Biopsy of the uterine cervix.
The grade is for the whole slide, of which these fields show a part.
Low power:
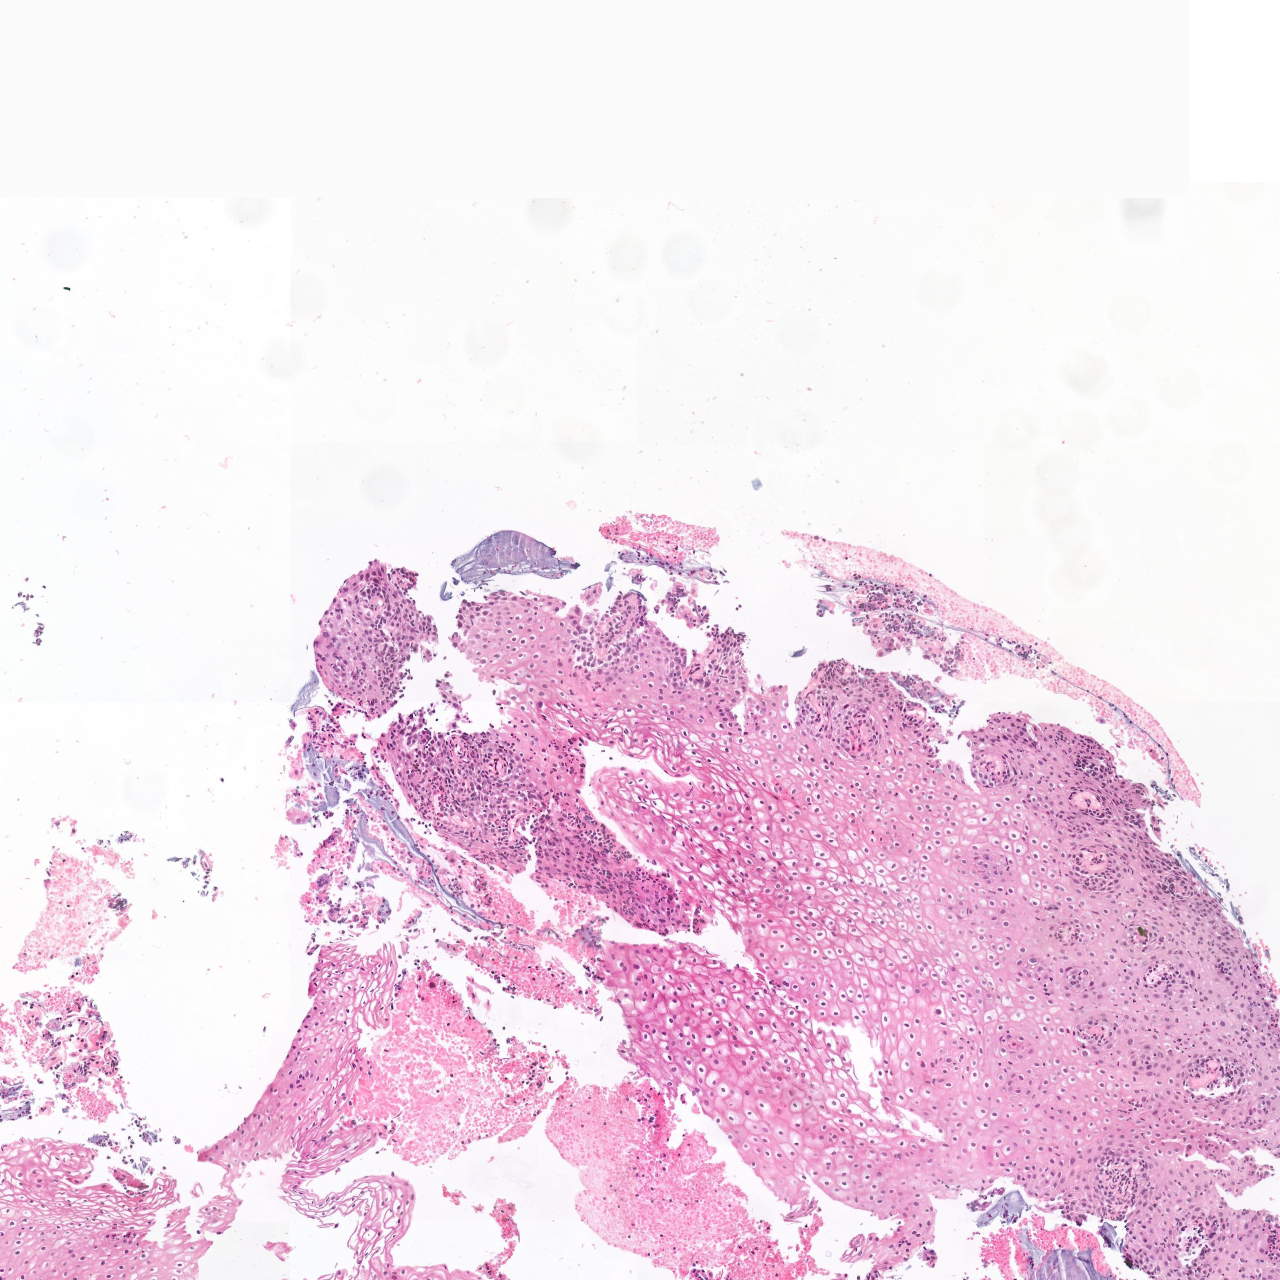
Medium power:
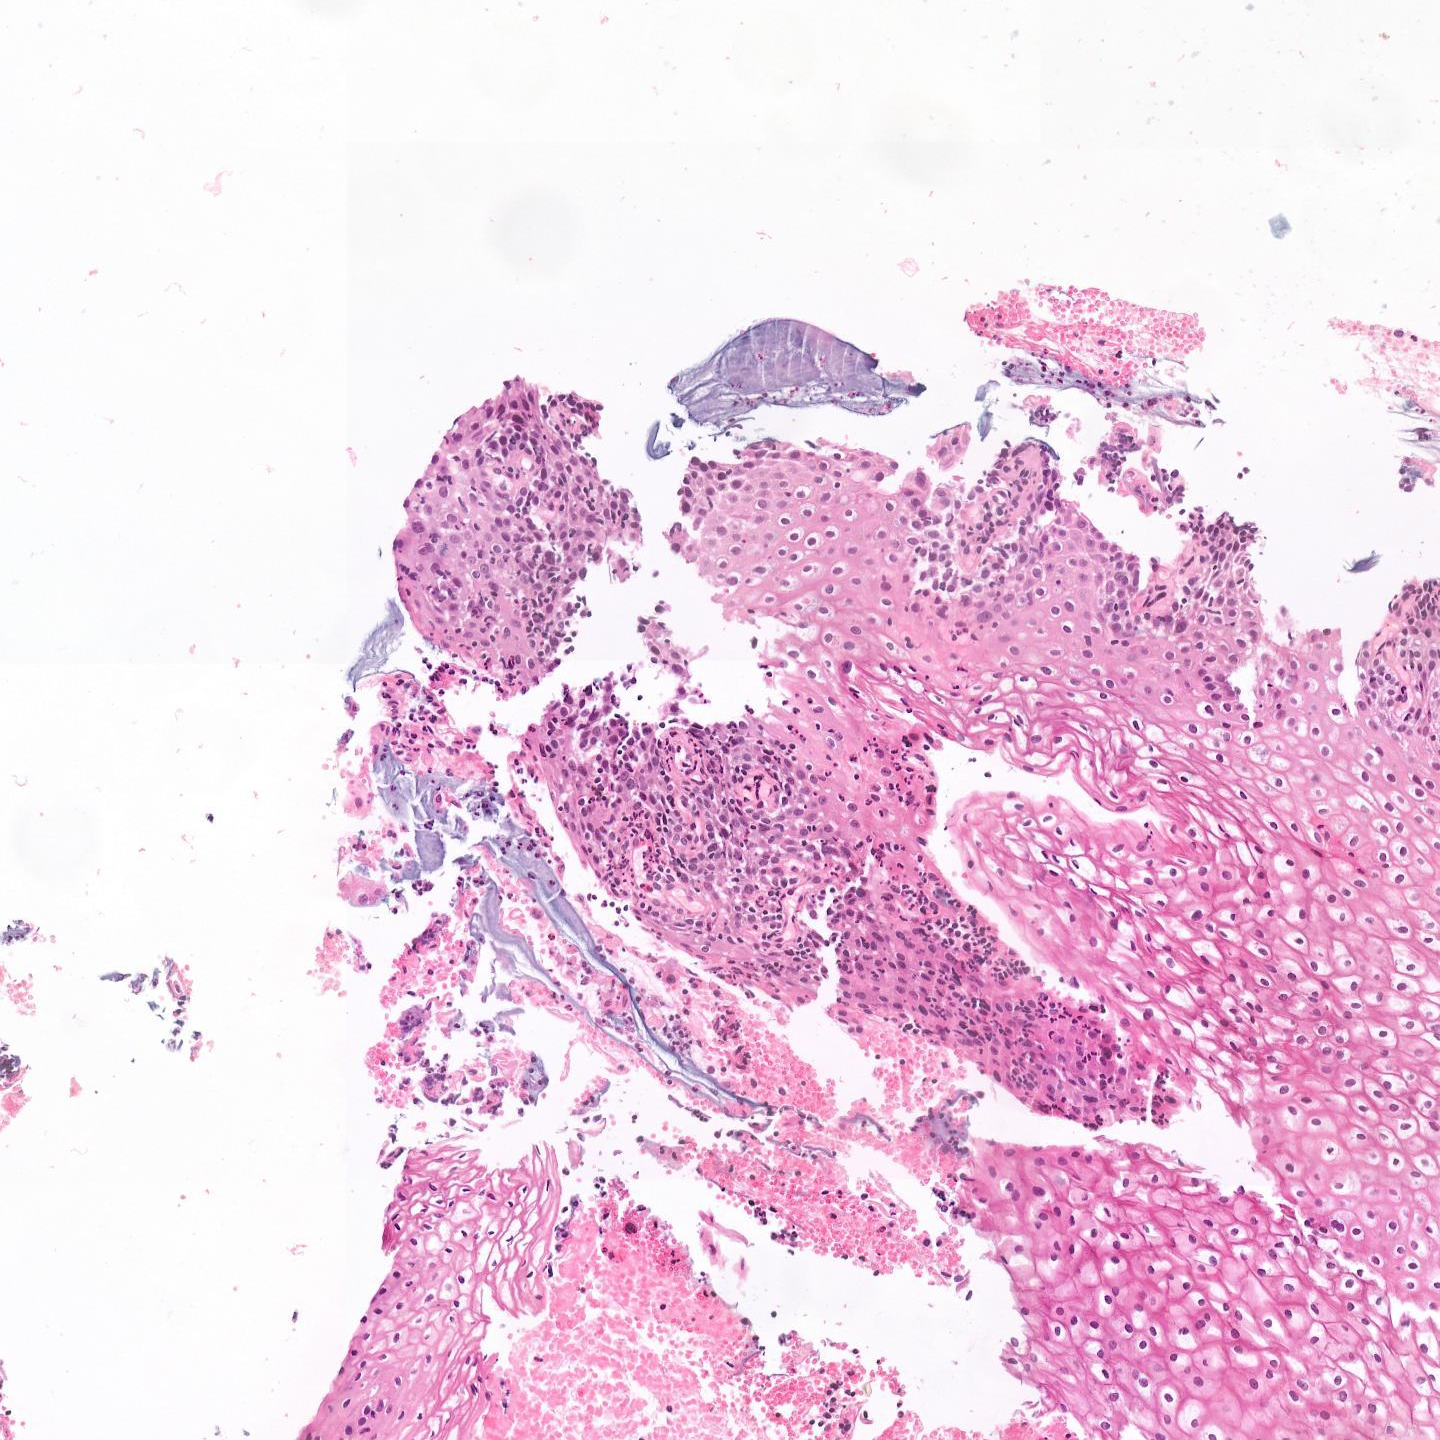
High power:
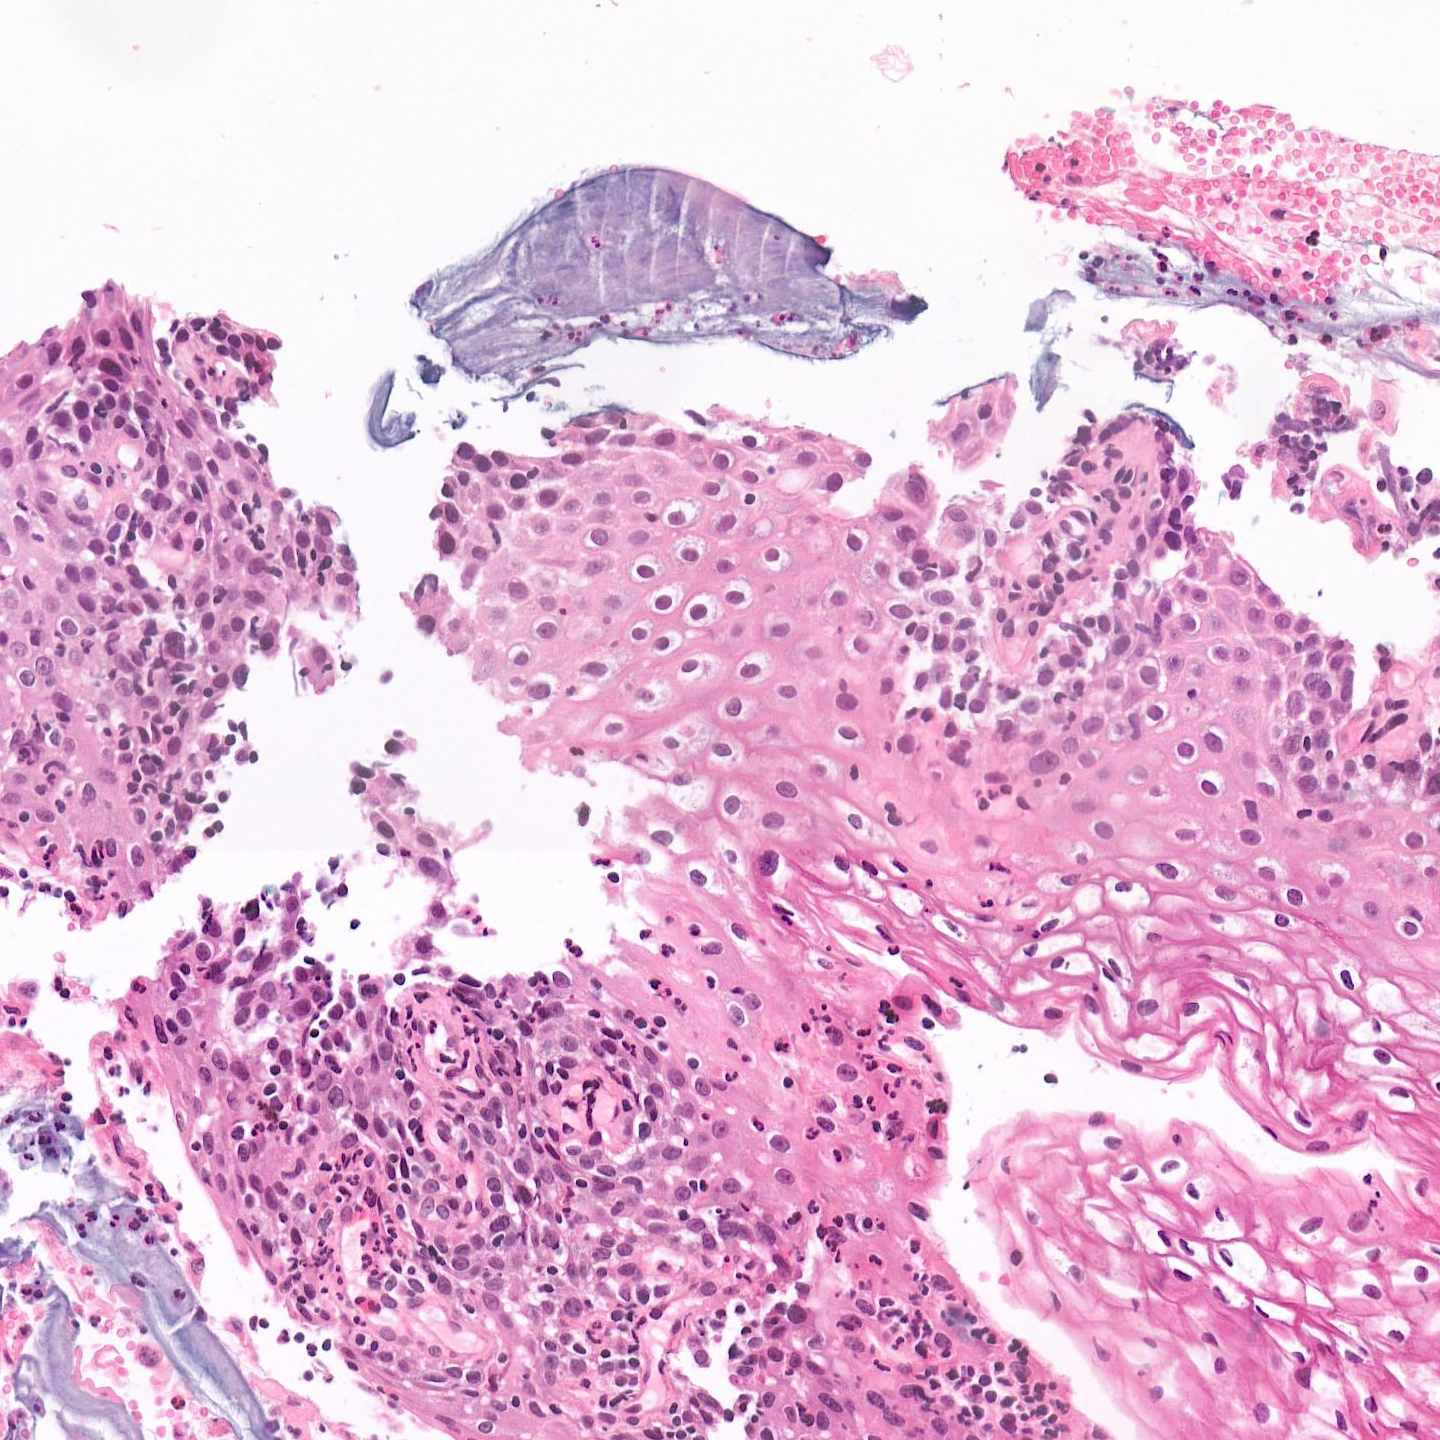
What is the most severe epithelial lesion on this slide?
Slide grade: benign.